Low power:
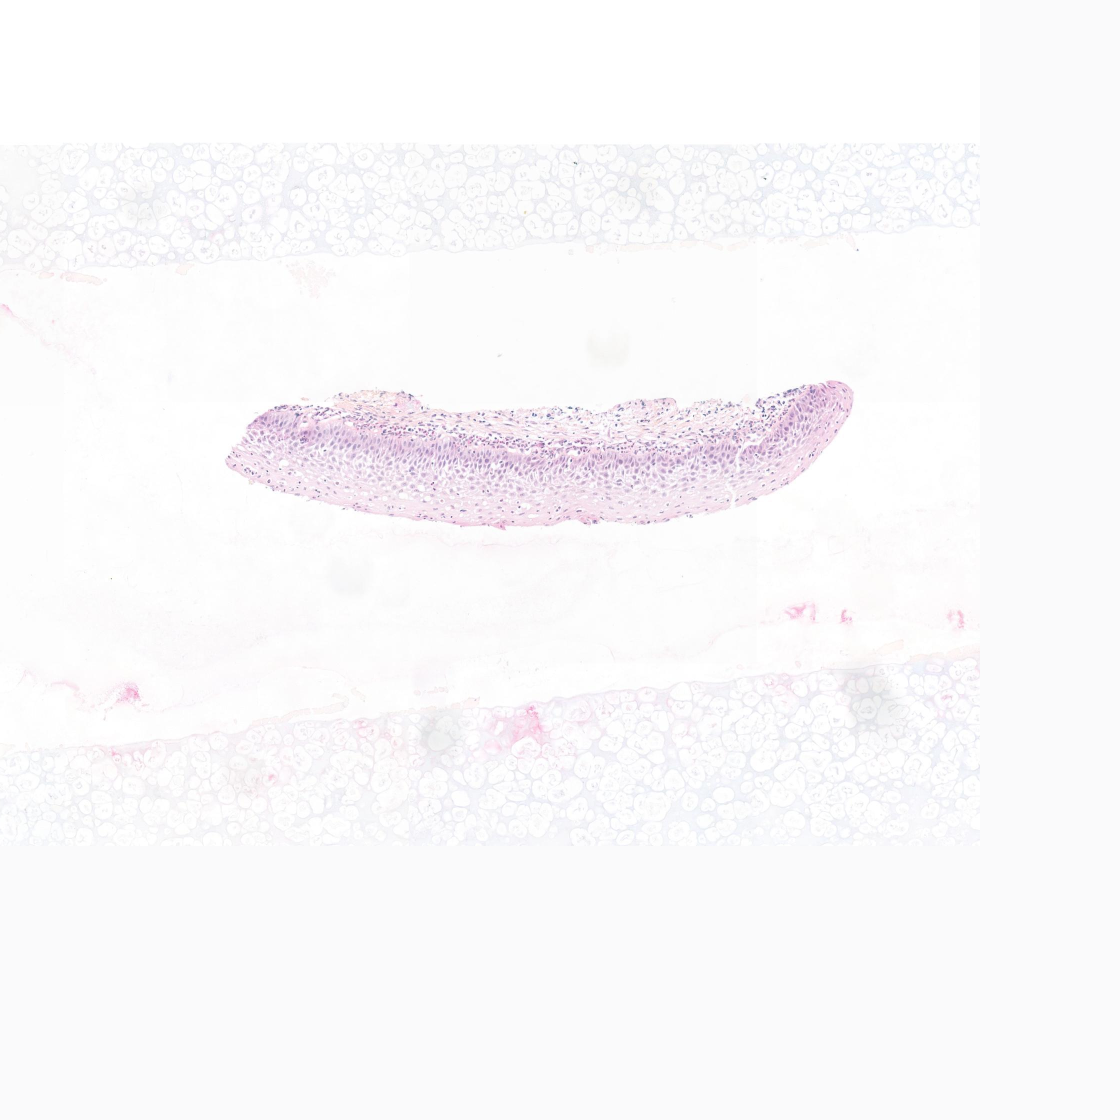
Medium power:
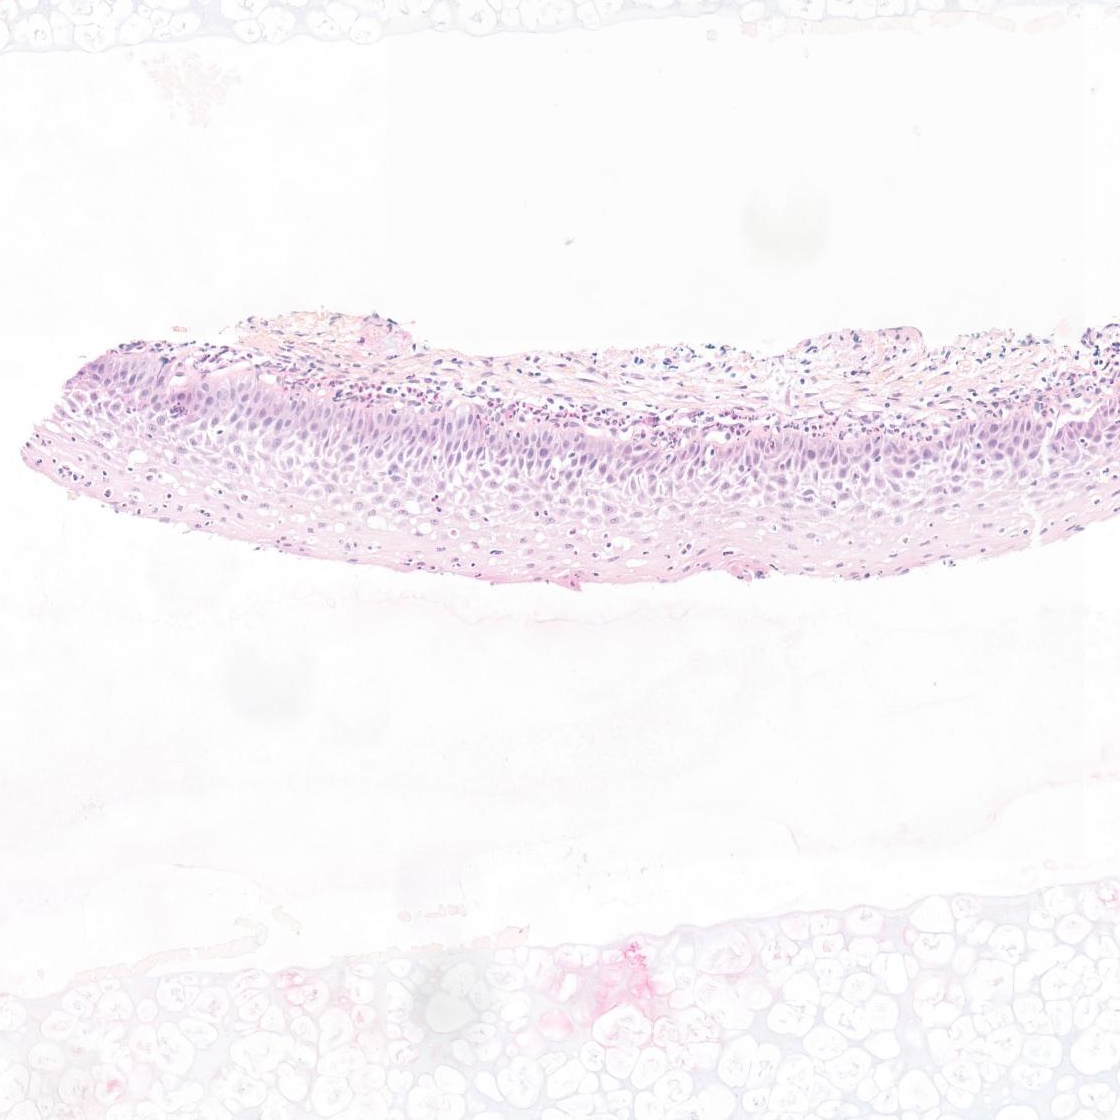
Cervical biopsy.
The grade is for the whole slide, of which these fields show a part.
Slide grade: benign.